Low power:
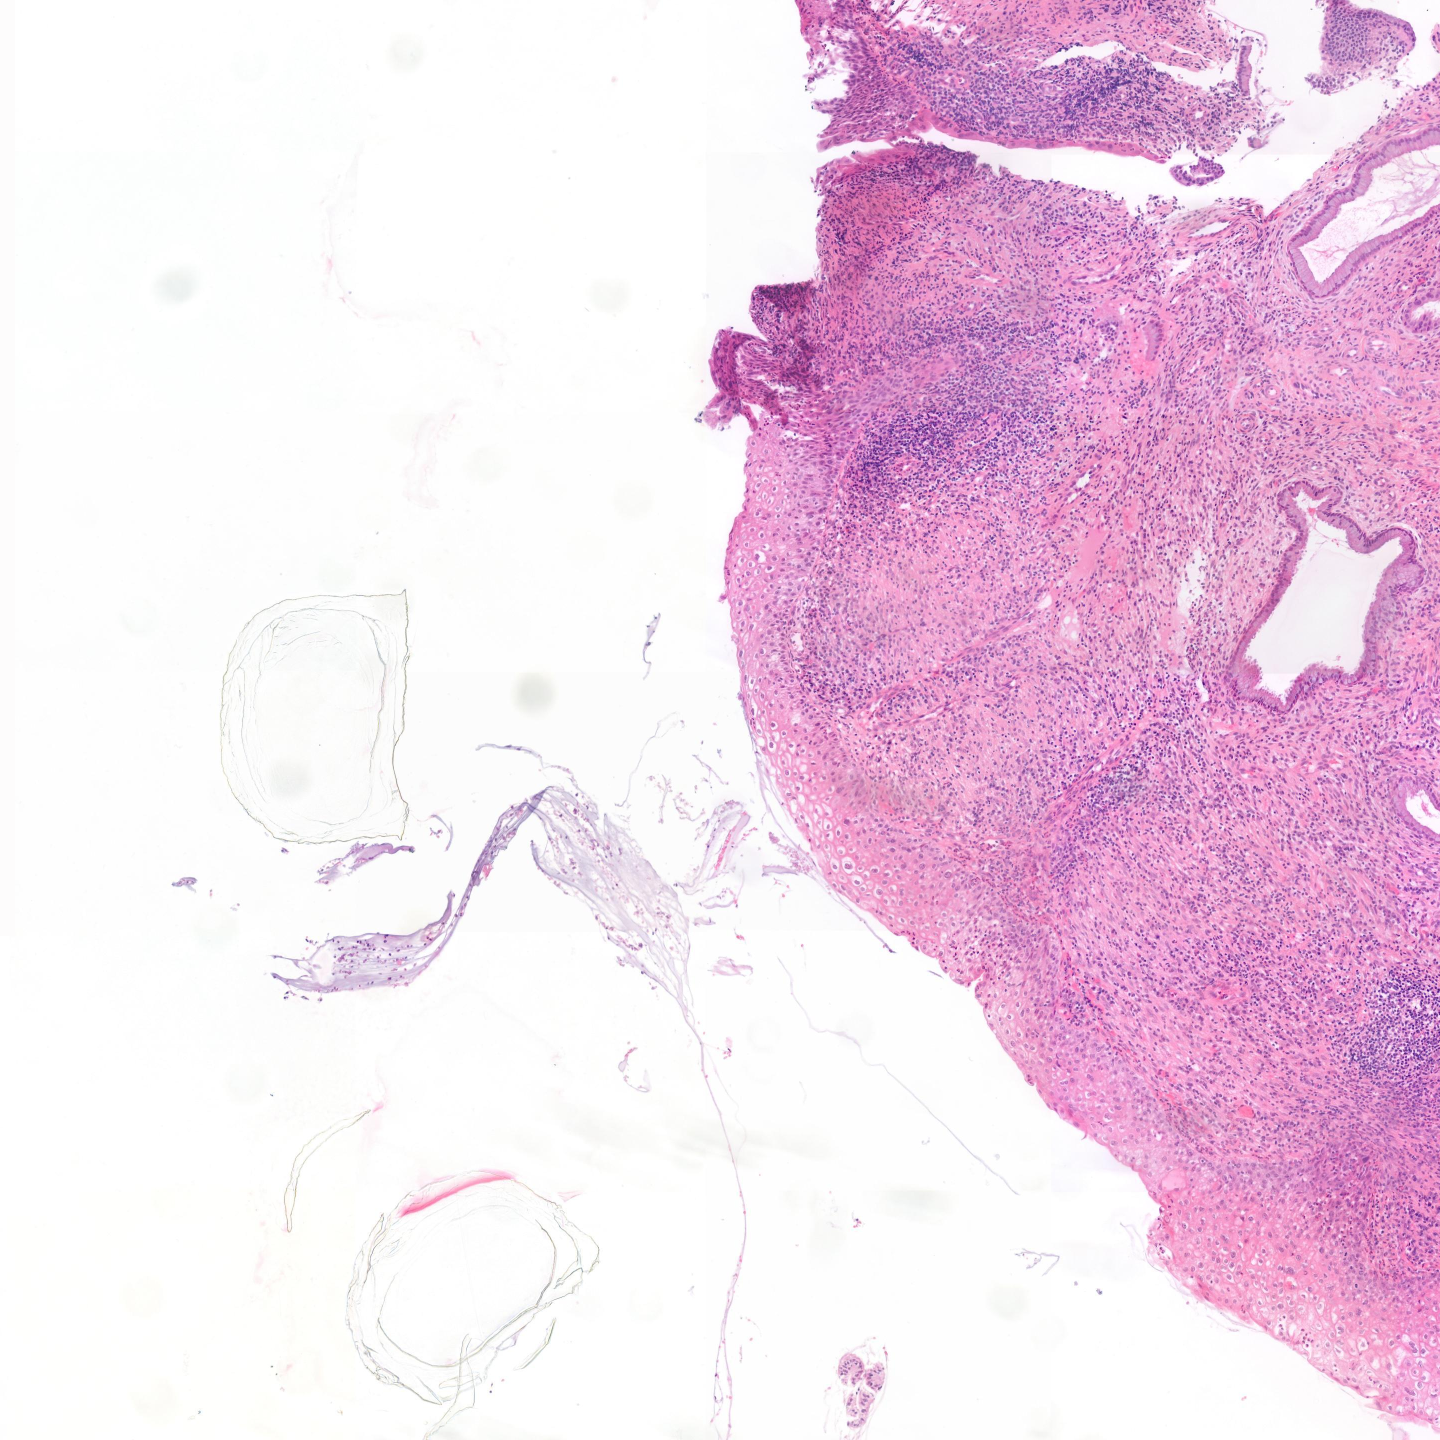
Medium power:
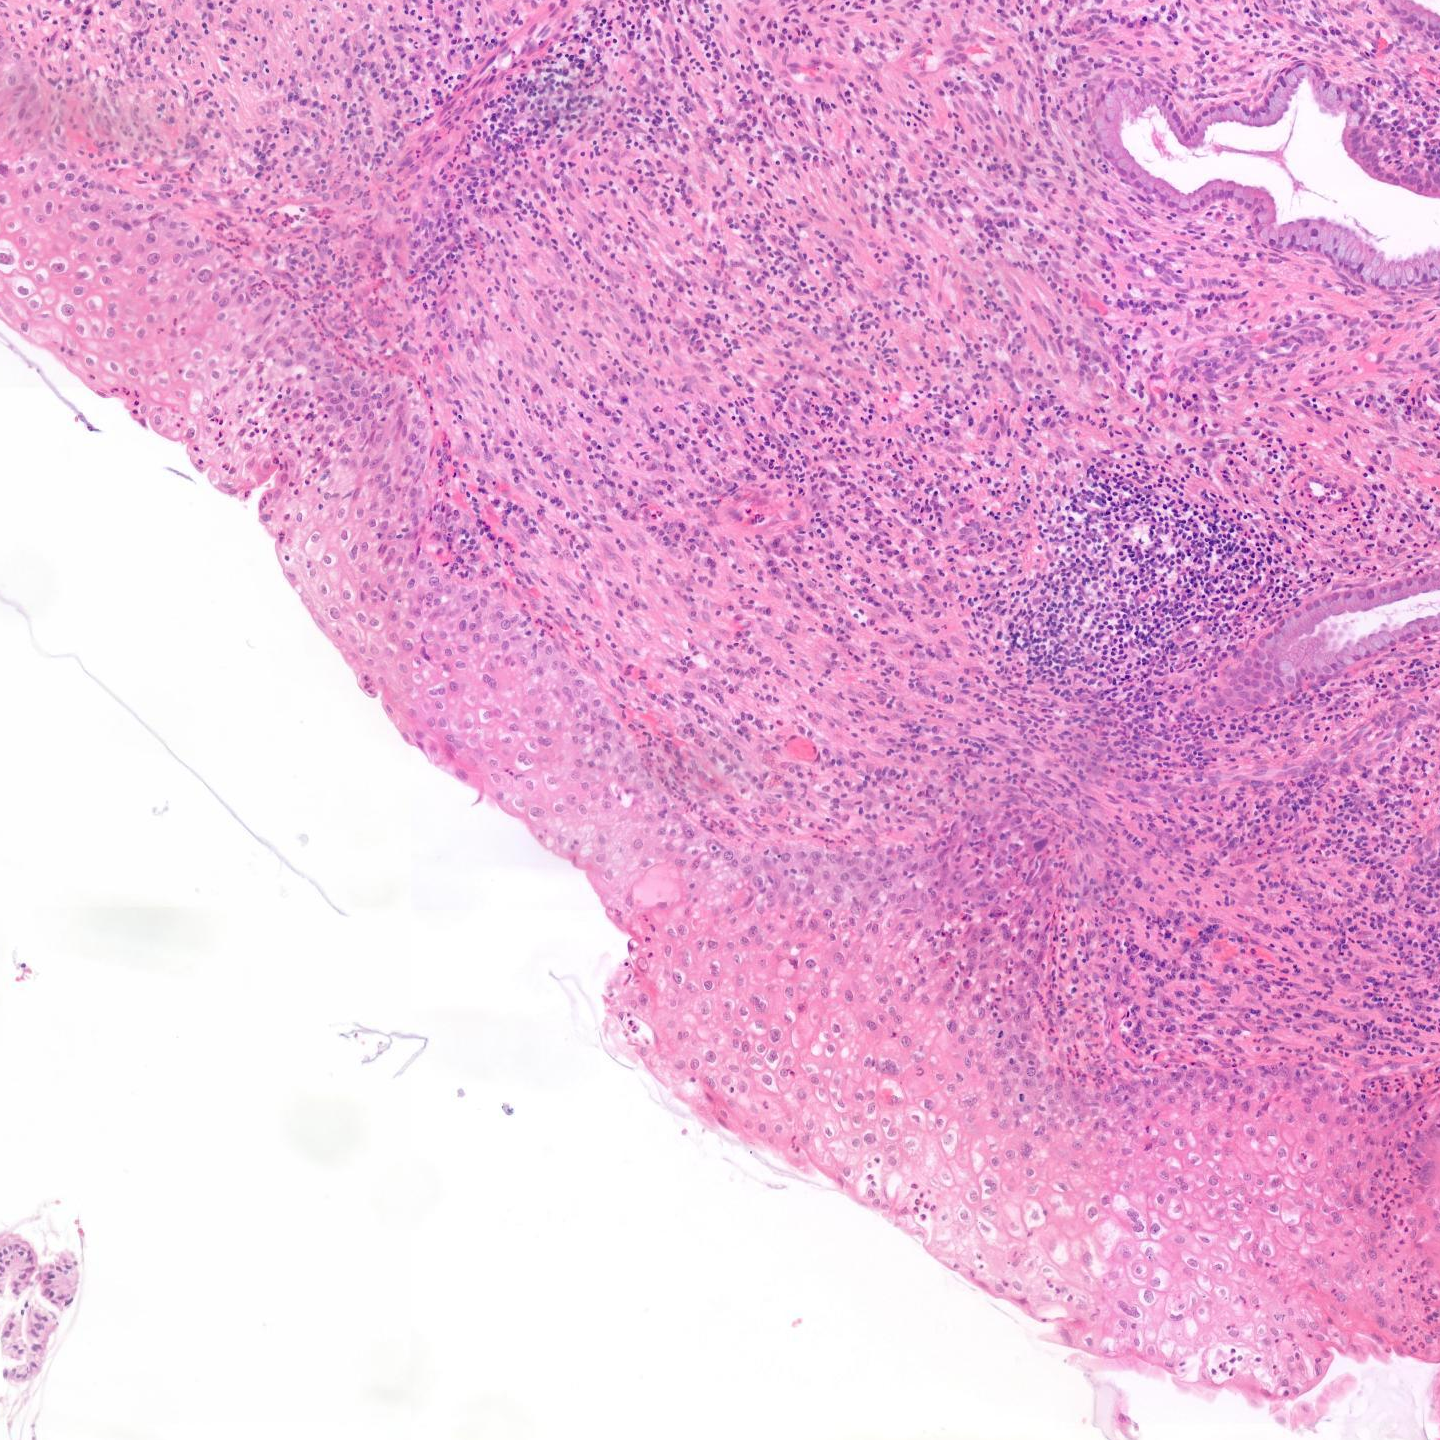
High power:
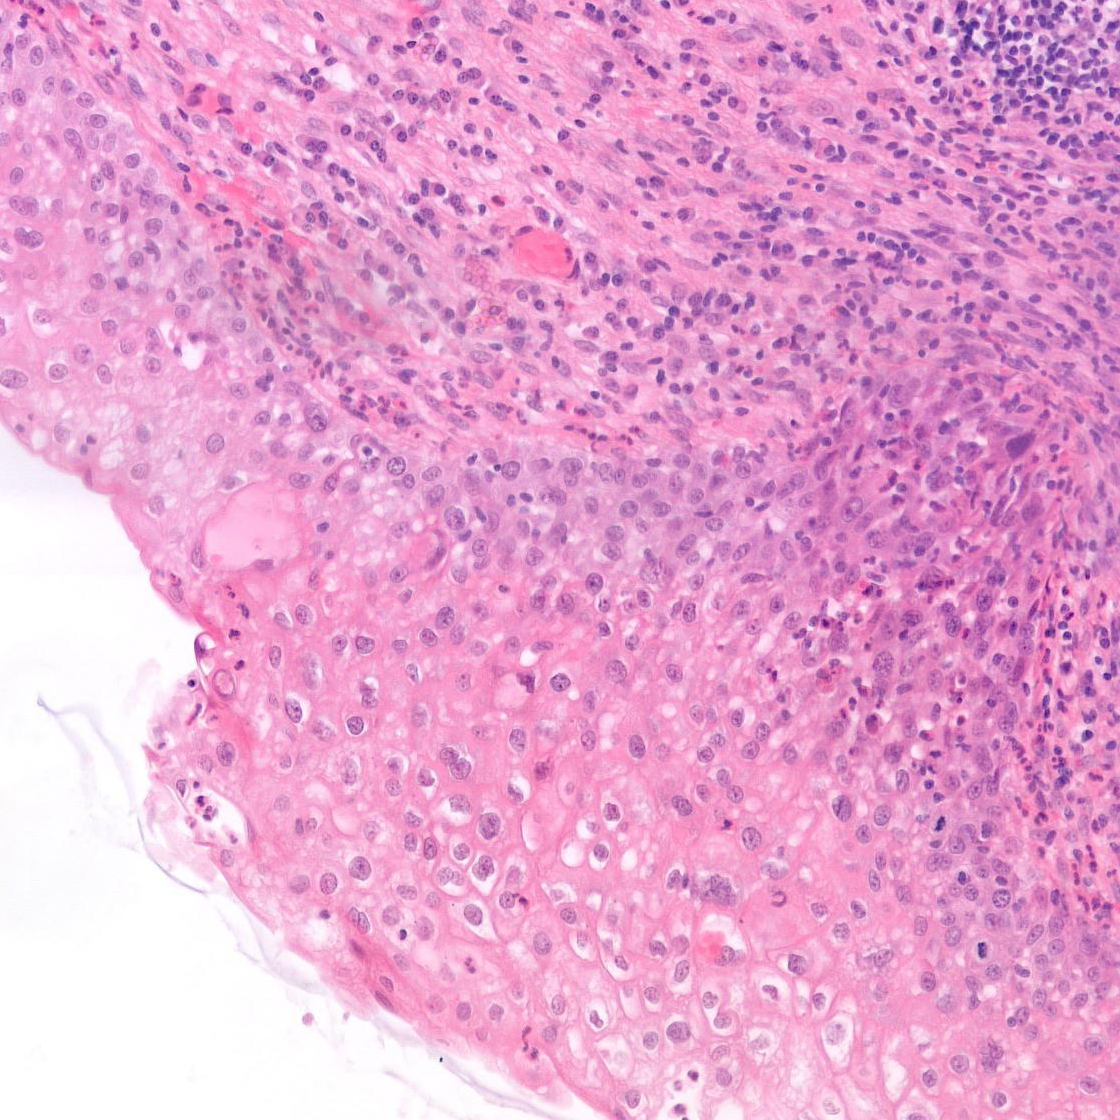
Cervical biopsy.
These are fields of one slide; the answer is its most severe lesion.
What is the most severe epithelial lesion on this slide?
Most severe finding on the slide: LSIL (low-grade squamous intraepithelial lesion).